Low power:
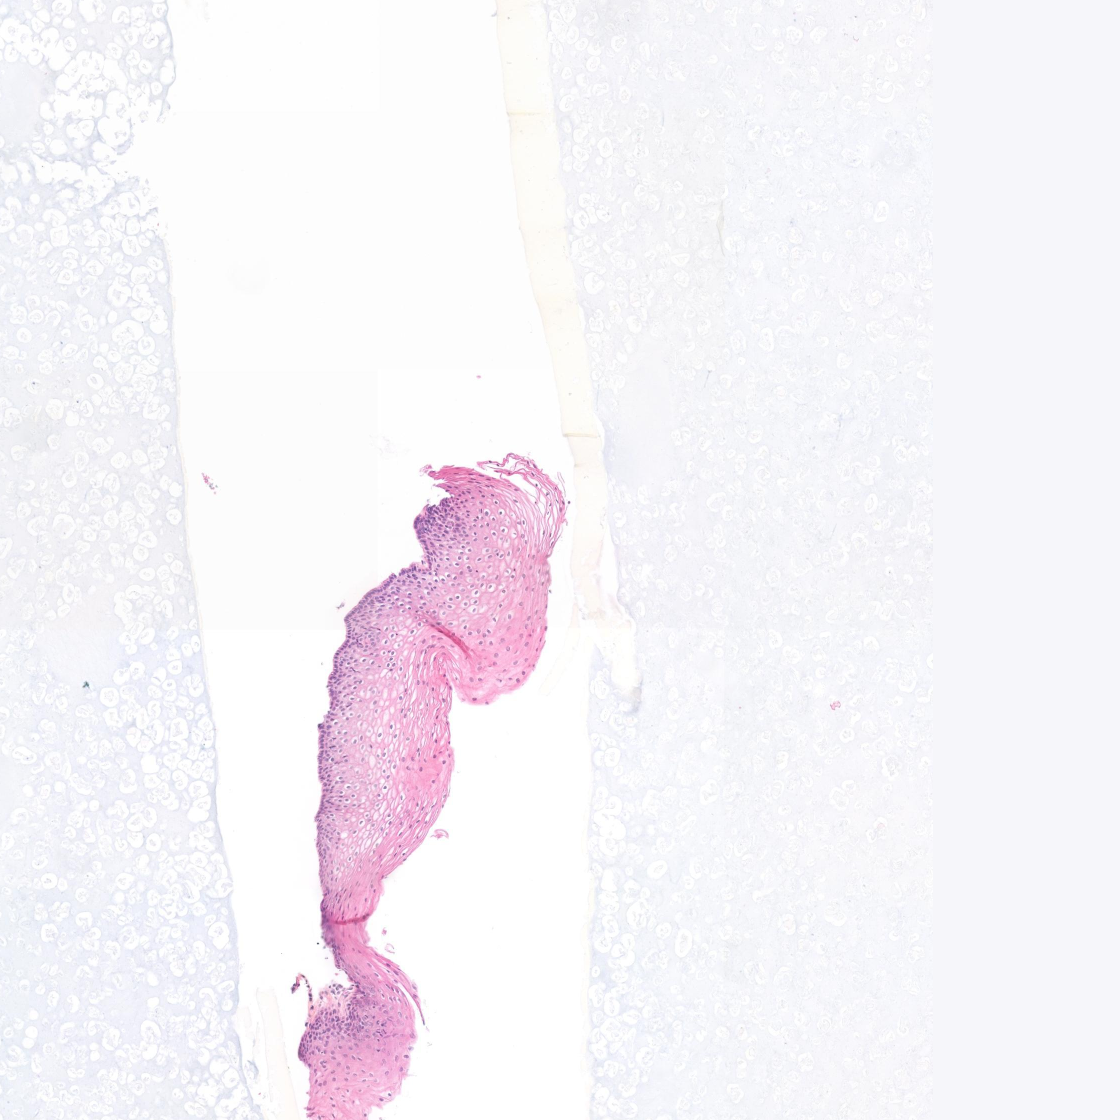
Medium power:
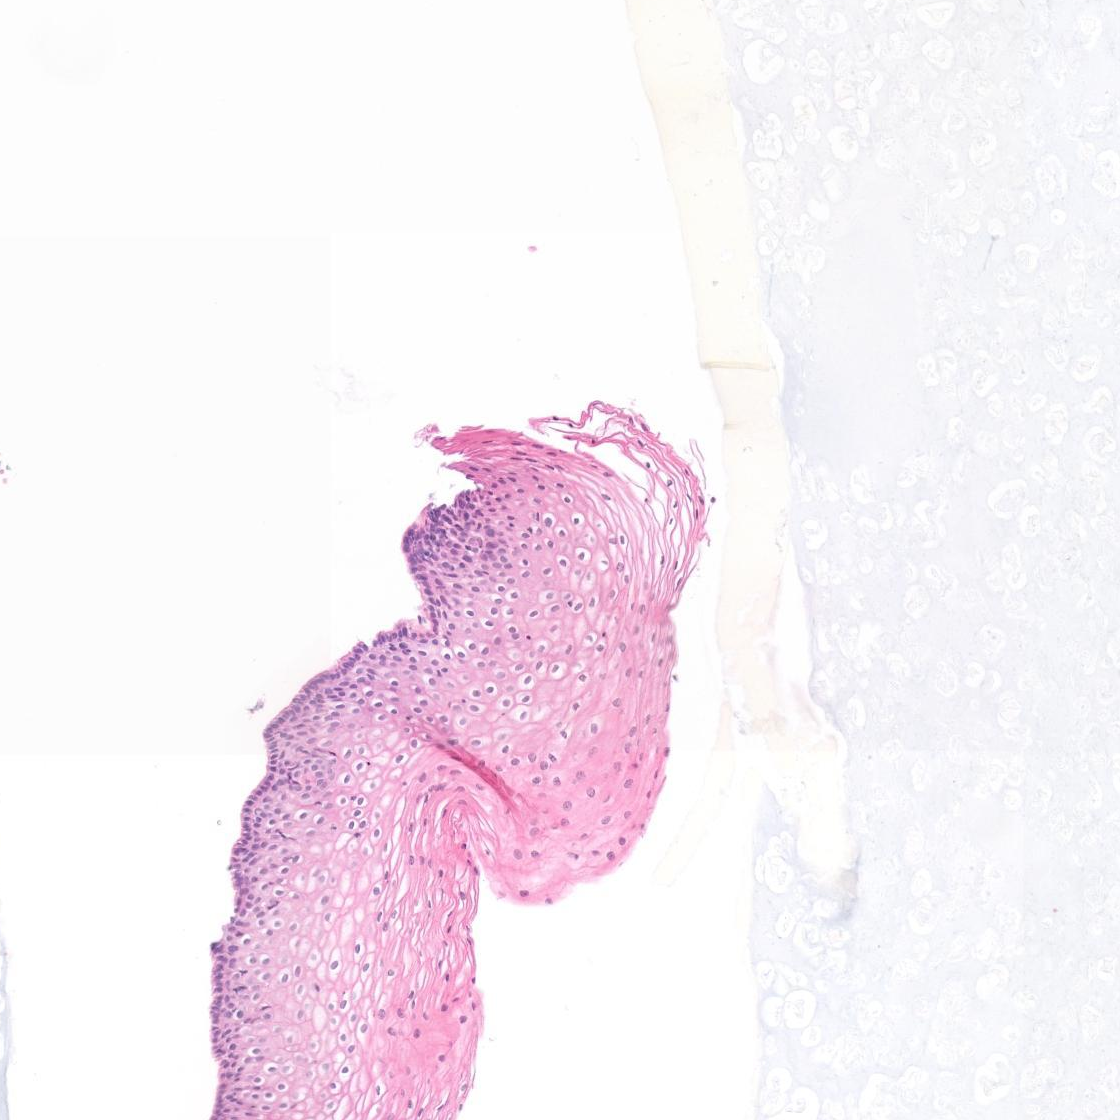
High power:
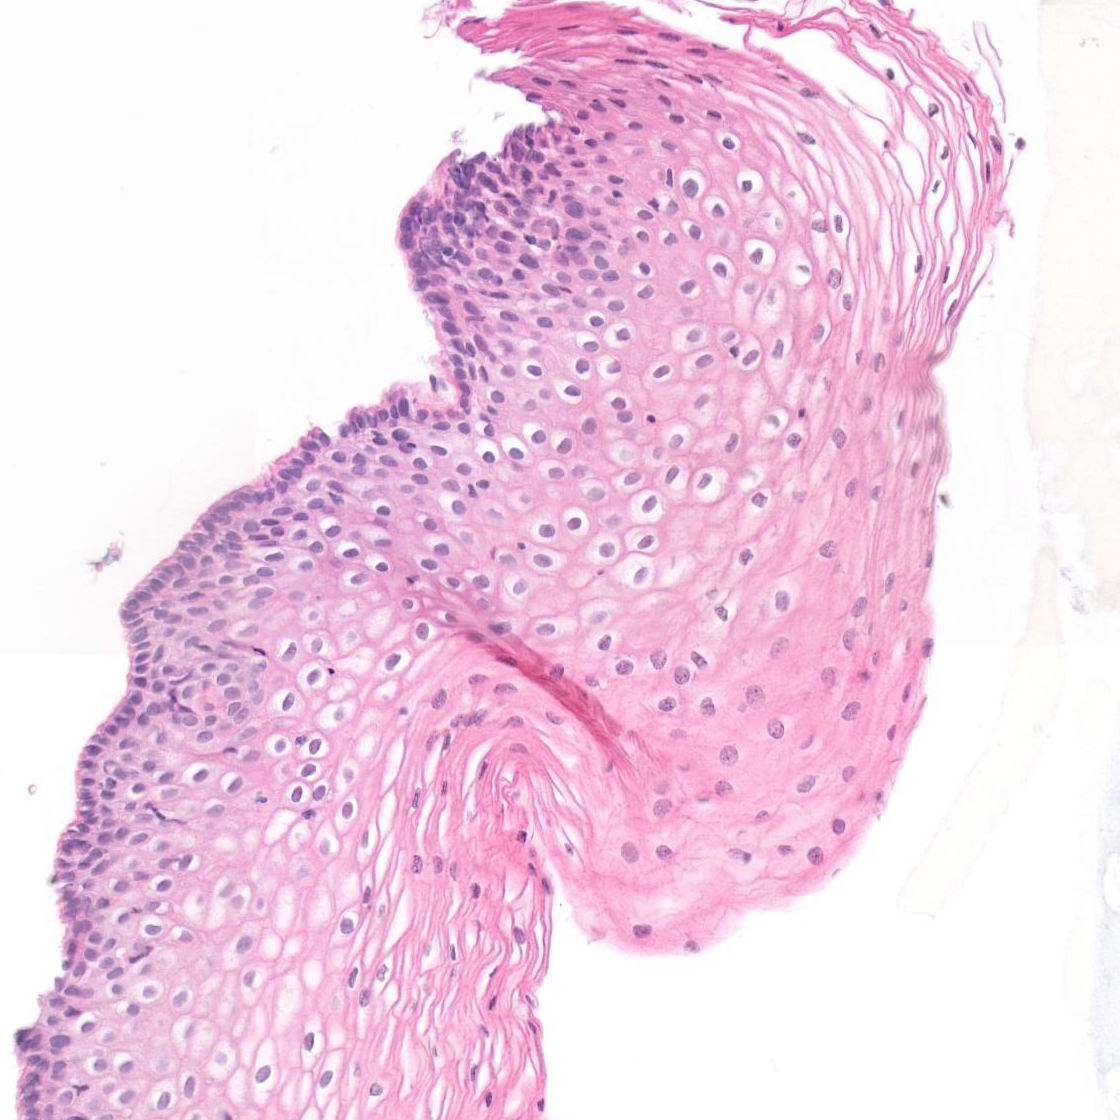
Biopsy of the uterine cervix.
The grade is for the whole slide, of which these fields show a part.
Most severe finding on the slide: low-grade squamous intraepithelial lesion.